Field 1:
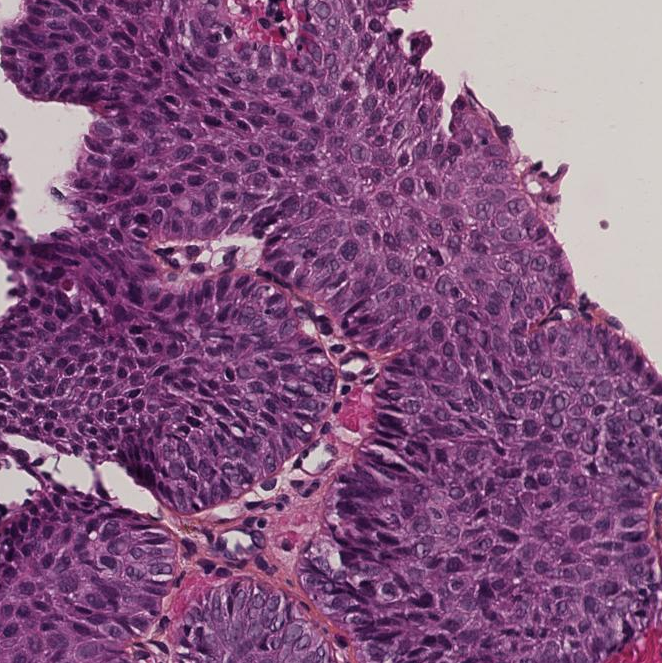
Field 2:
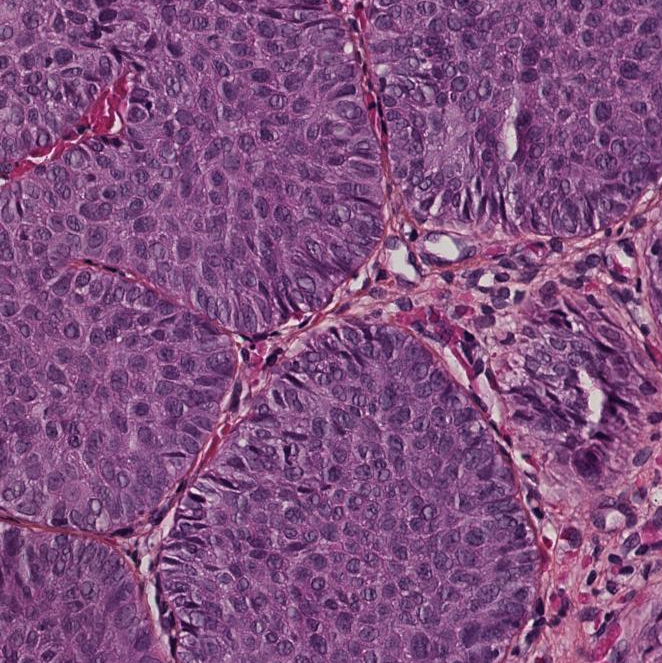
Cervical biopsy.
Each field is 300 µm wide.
Field 1: high-grade squamous intraepithelial lesion.
Field 2: high-grade squamous intraepithelial lesion.